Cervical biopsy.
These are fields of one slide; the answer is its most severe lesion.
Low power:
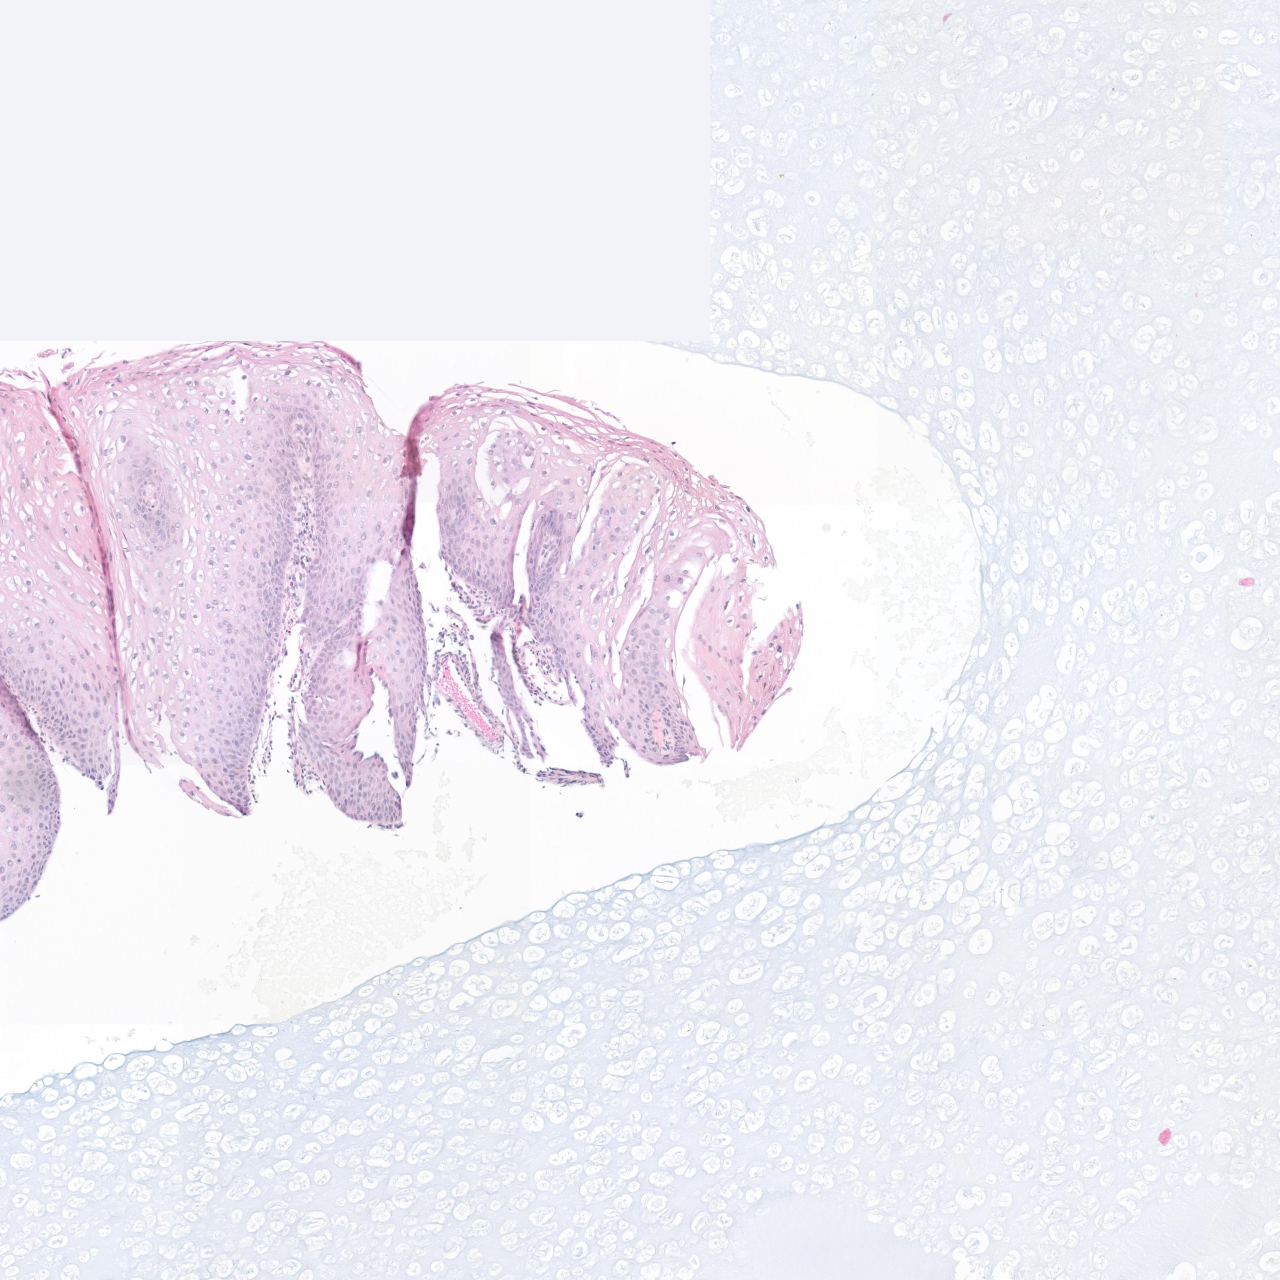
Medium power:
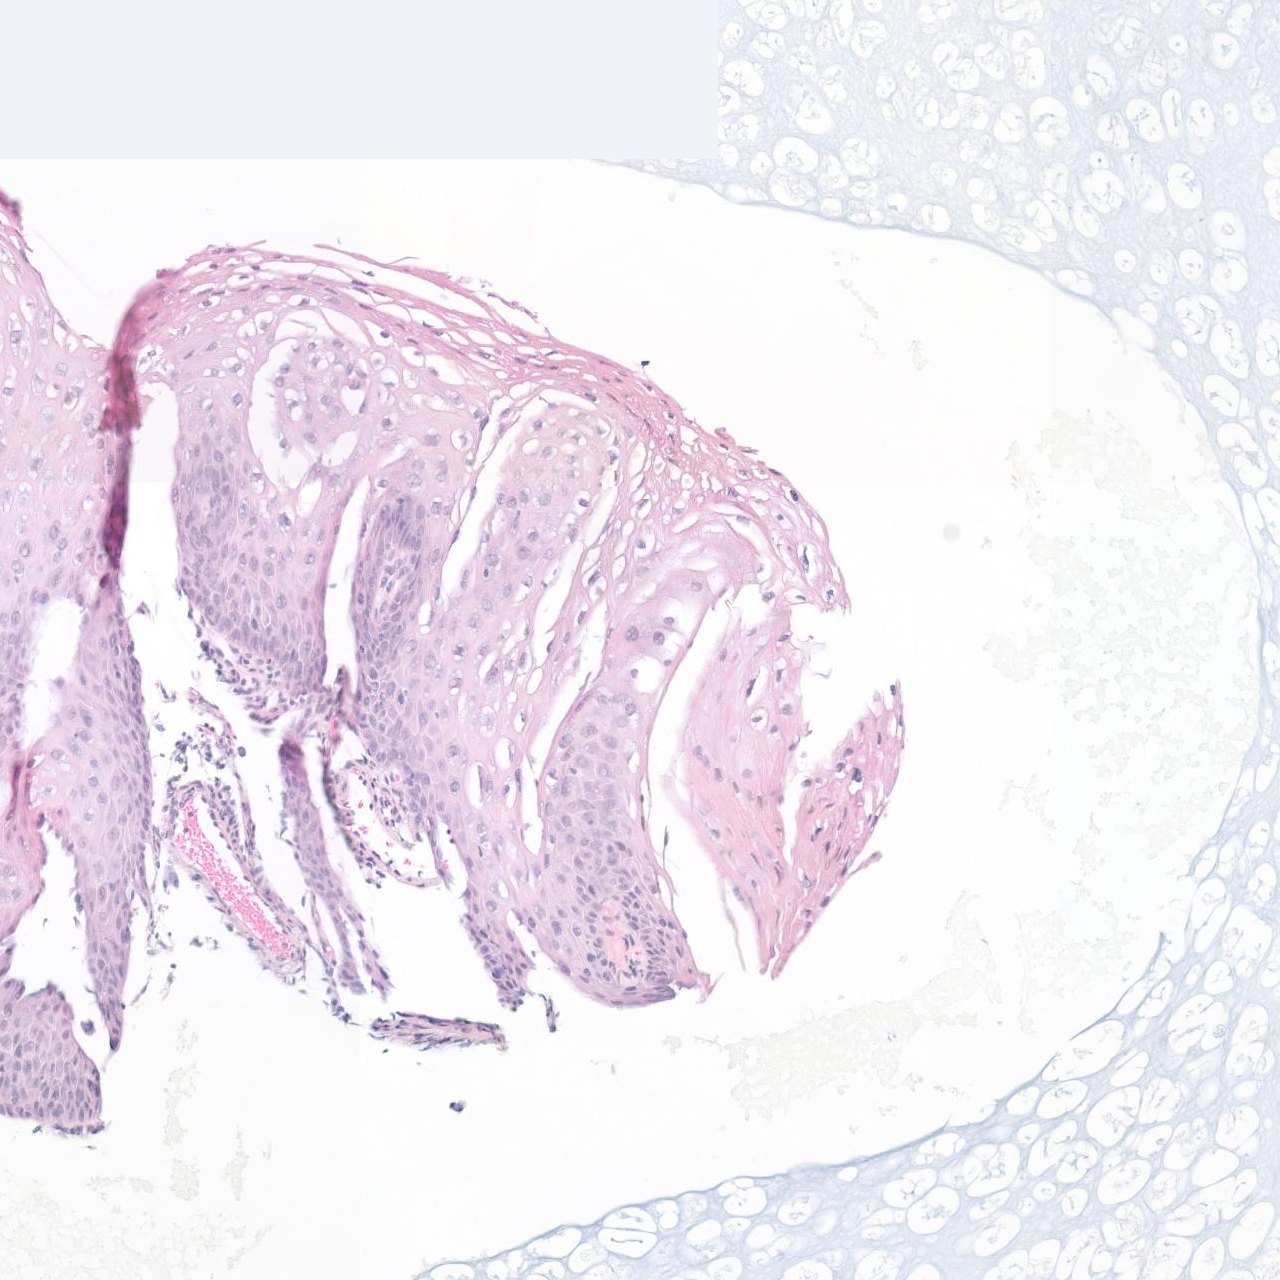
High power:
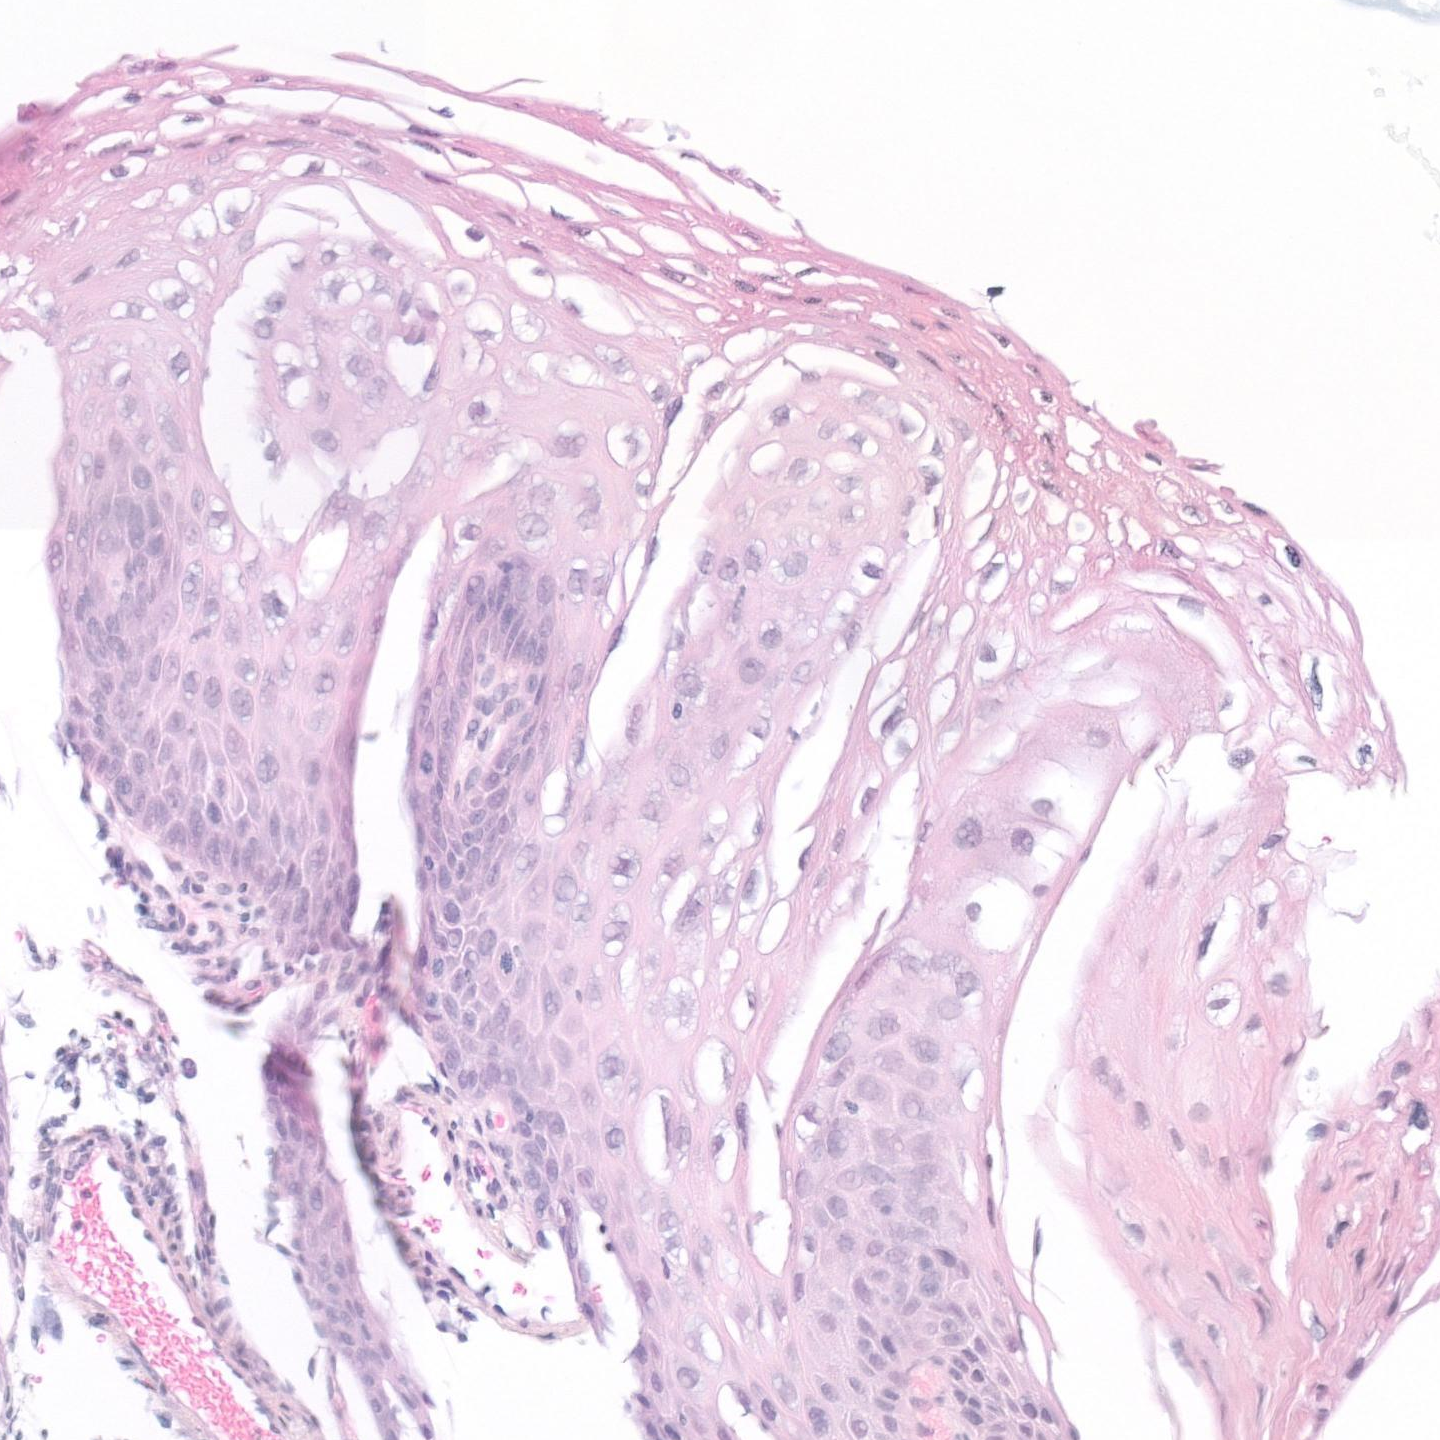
Slide grade: LSIL (low-grade squamous intraepithelial lesion).